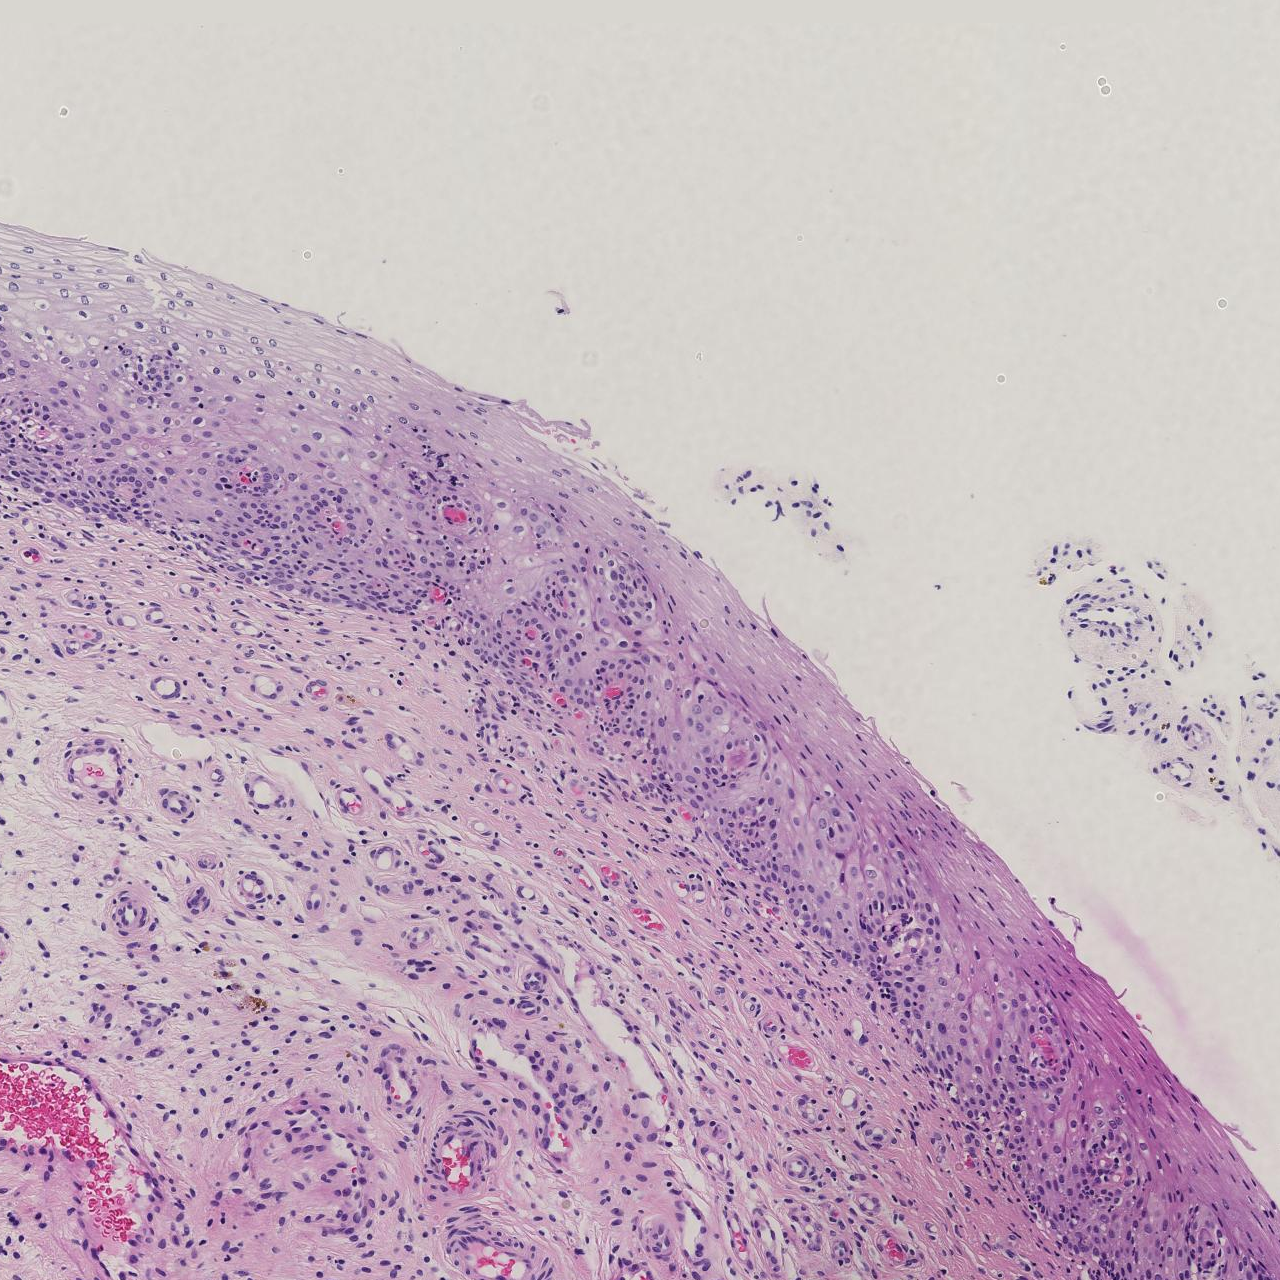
Cervical biopsy.
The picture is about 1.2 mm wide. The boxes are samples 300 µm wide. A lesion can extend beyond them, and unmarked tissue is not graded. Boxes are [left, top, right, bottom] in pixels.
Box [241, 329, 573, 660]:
Benign (normal or subnormal).
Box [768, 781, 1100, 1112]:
Benign (normal or subnormal).